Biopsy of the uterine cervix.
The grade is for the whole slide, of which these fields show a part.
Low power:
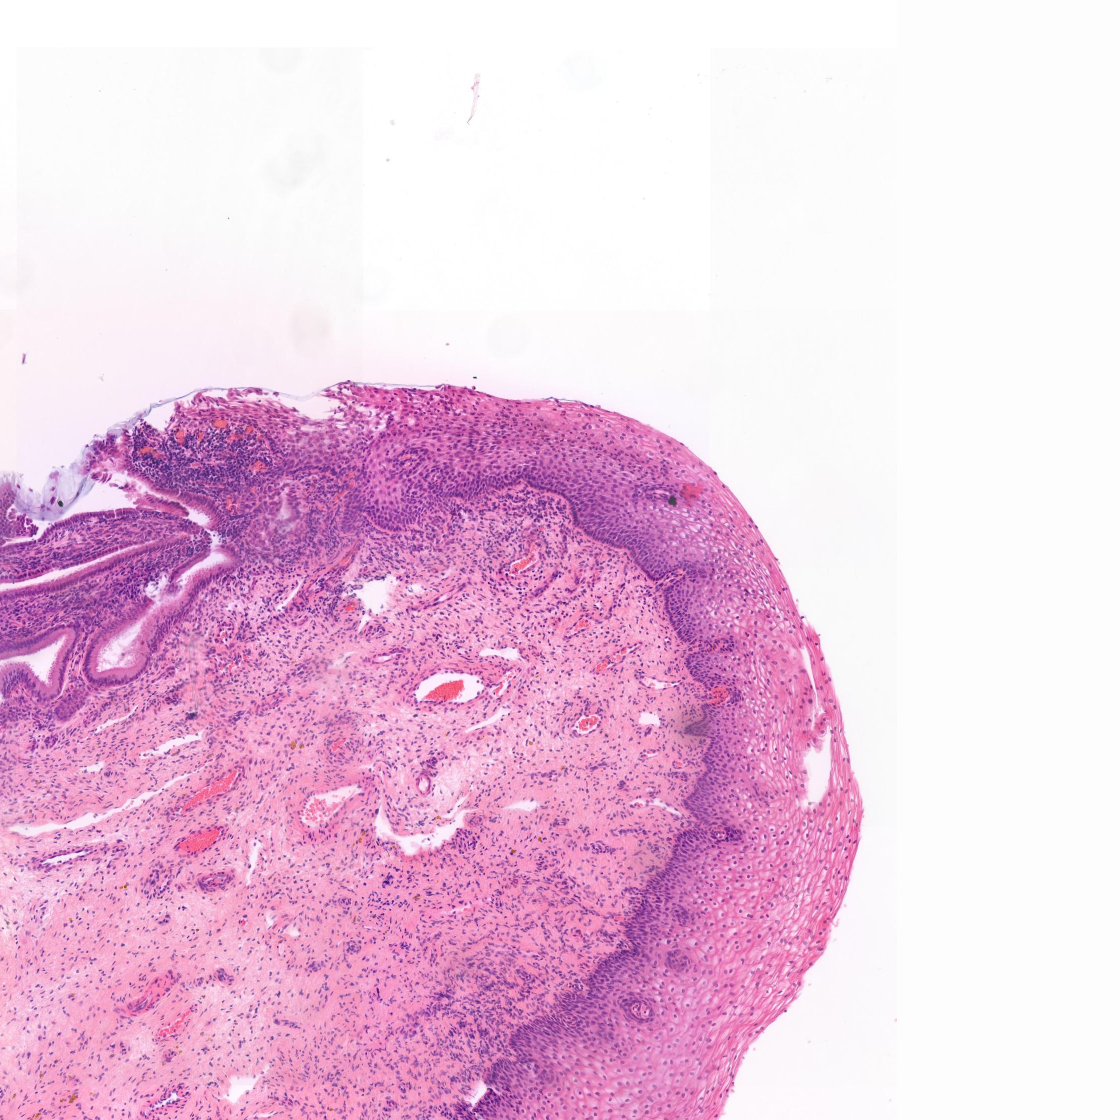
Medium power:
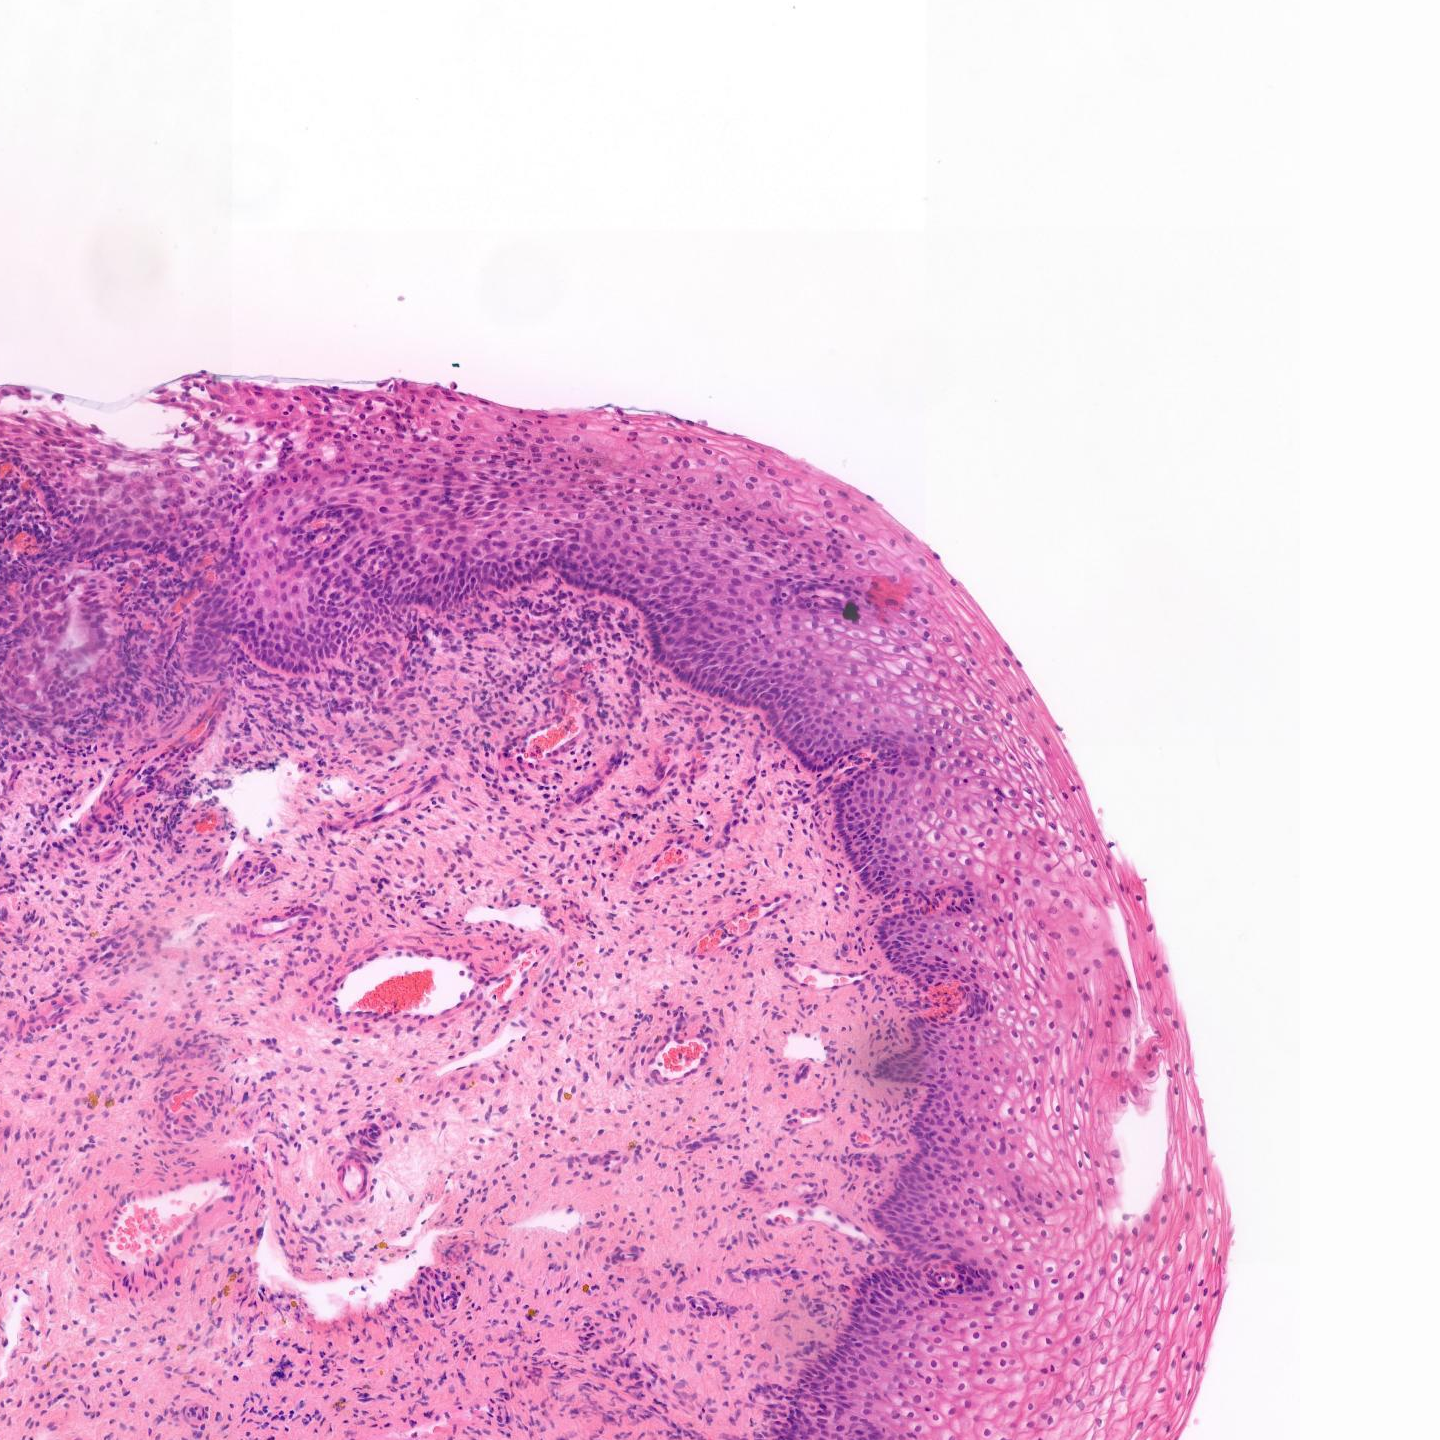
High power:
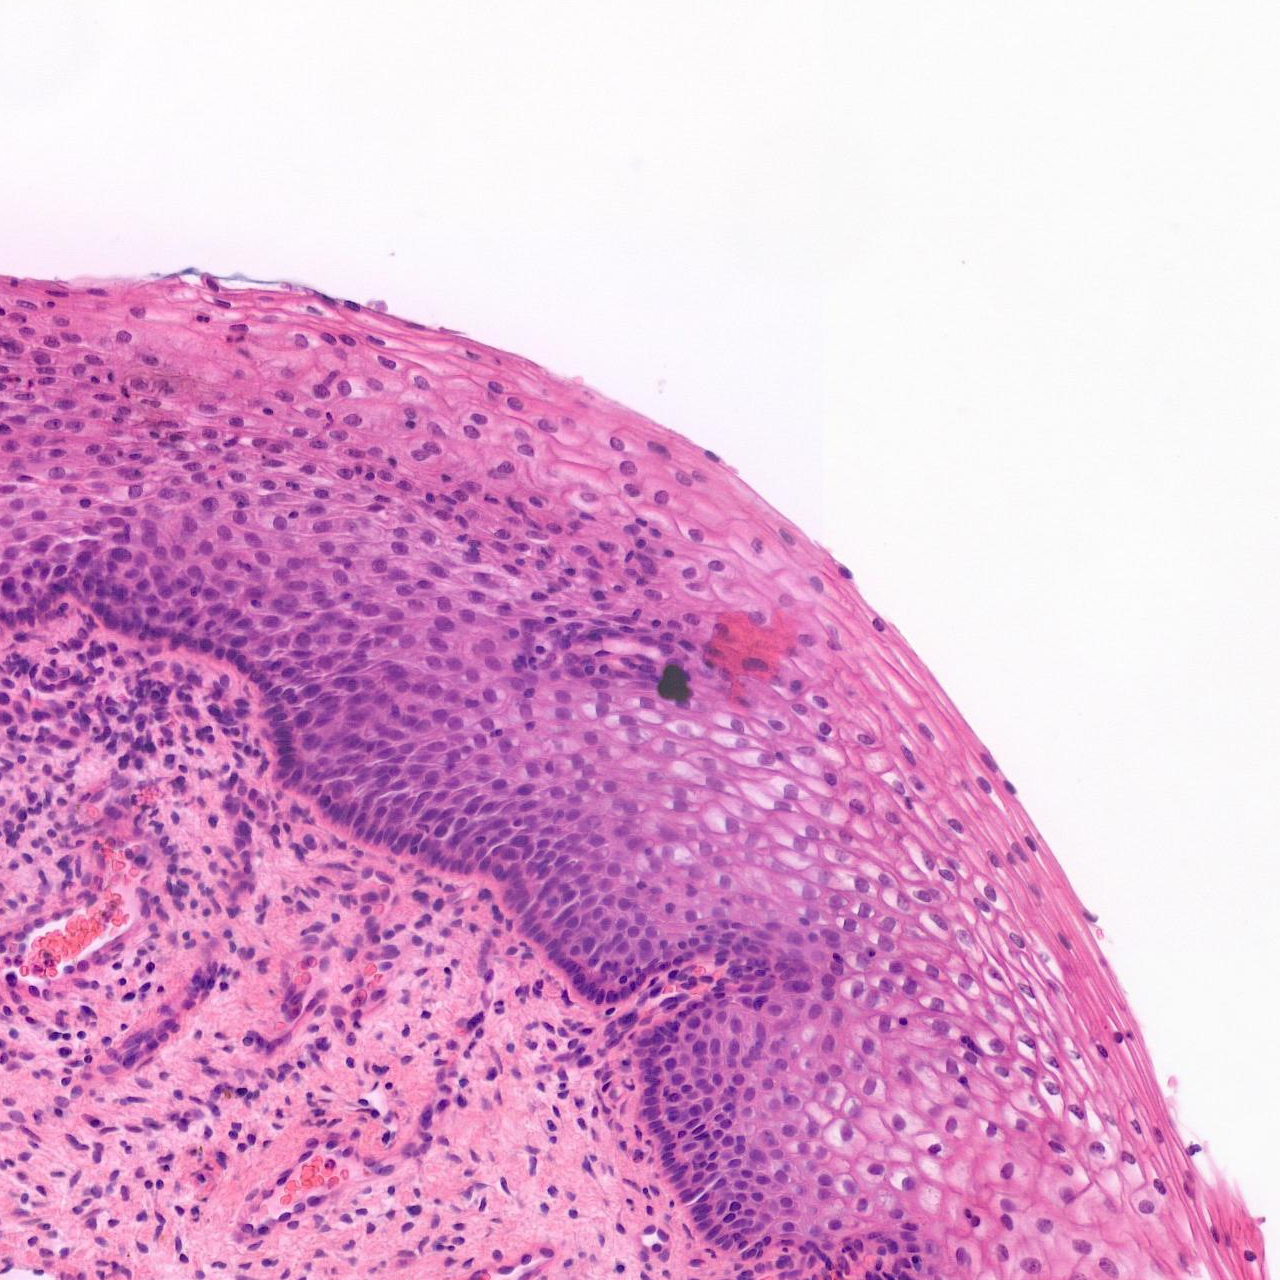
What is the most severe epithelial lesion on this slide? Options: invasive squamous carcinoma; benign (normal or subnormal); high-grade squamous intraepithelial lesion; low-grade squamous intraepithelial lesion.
Benign (normal or subnormal).